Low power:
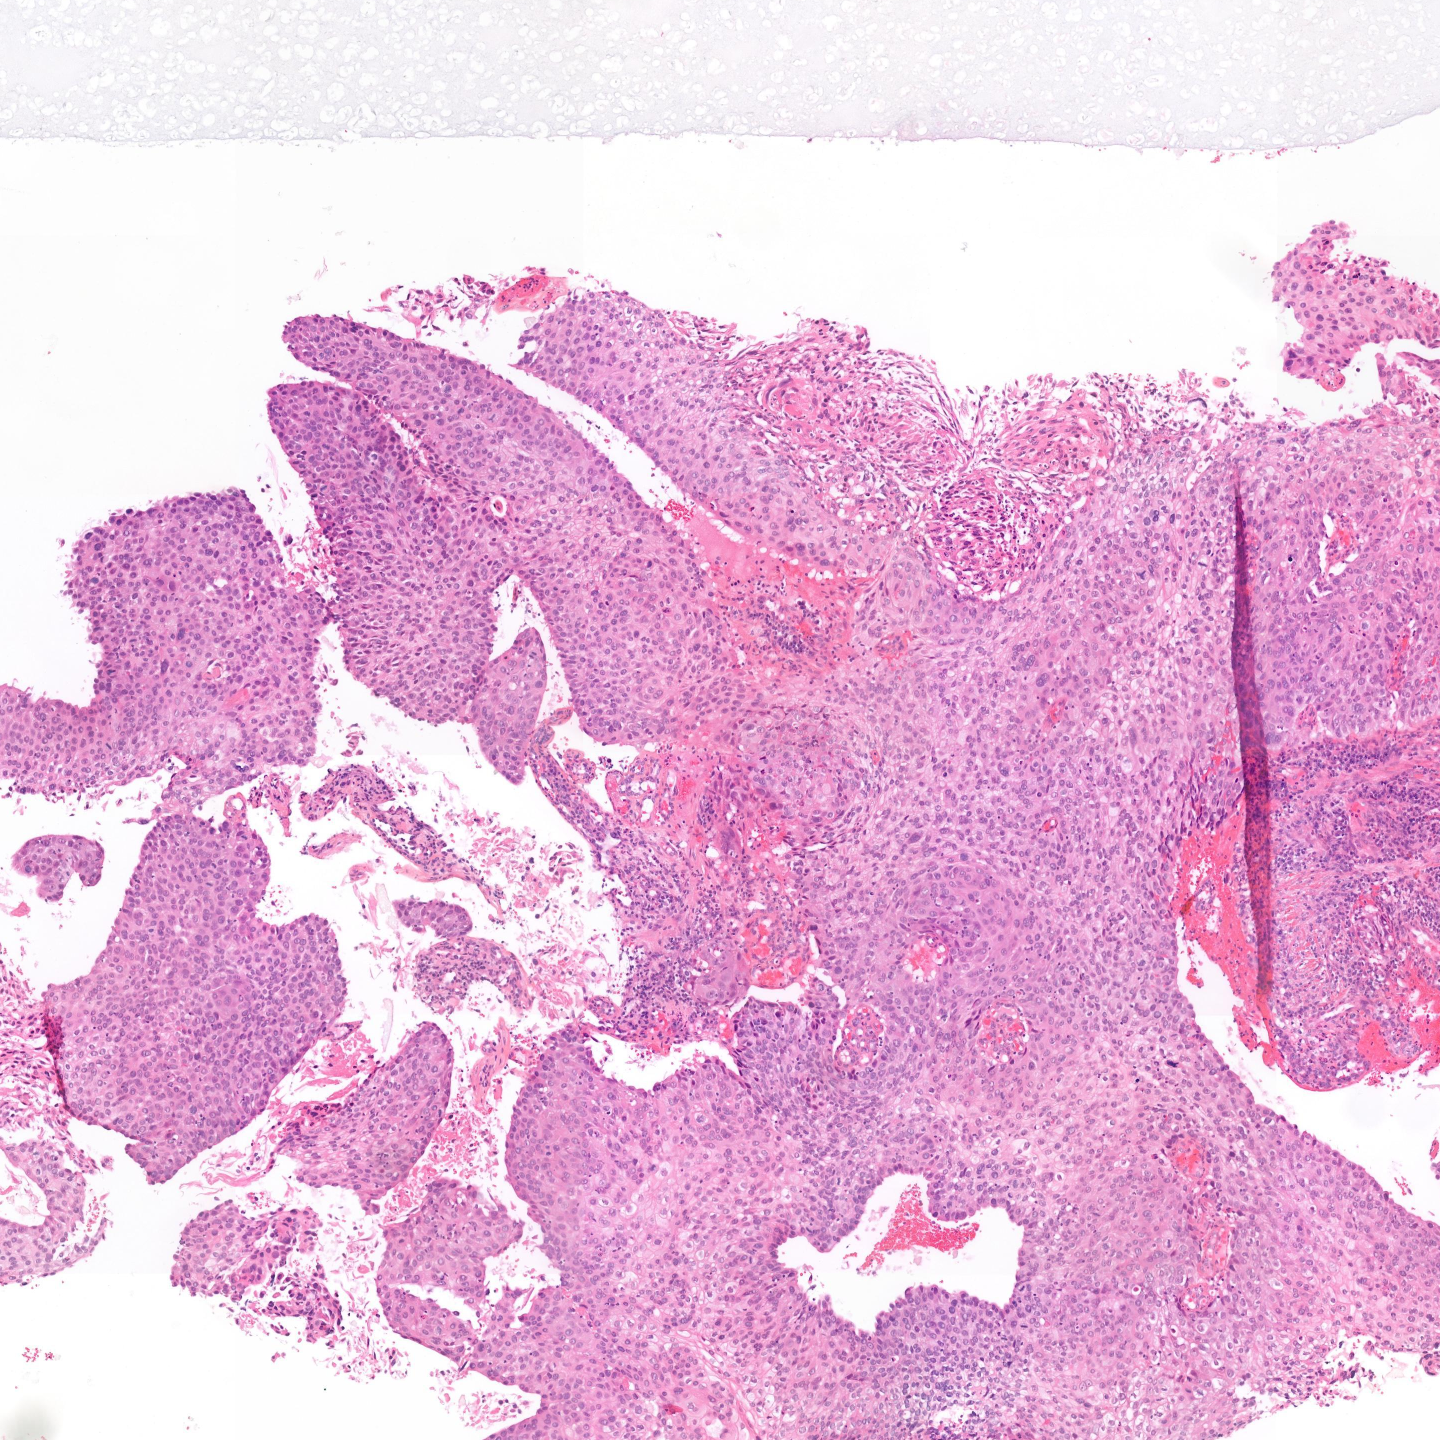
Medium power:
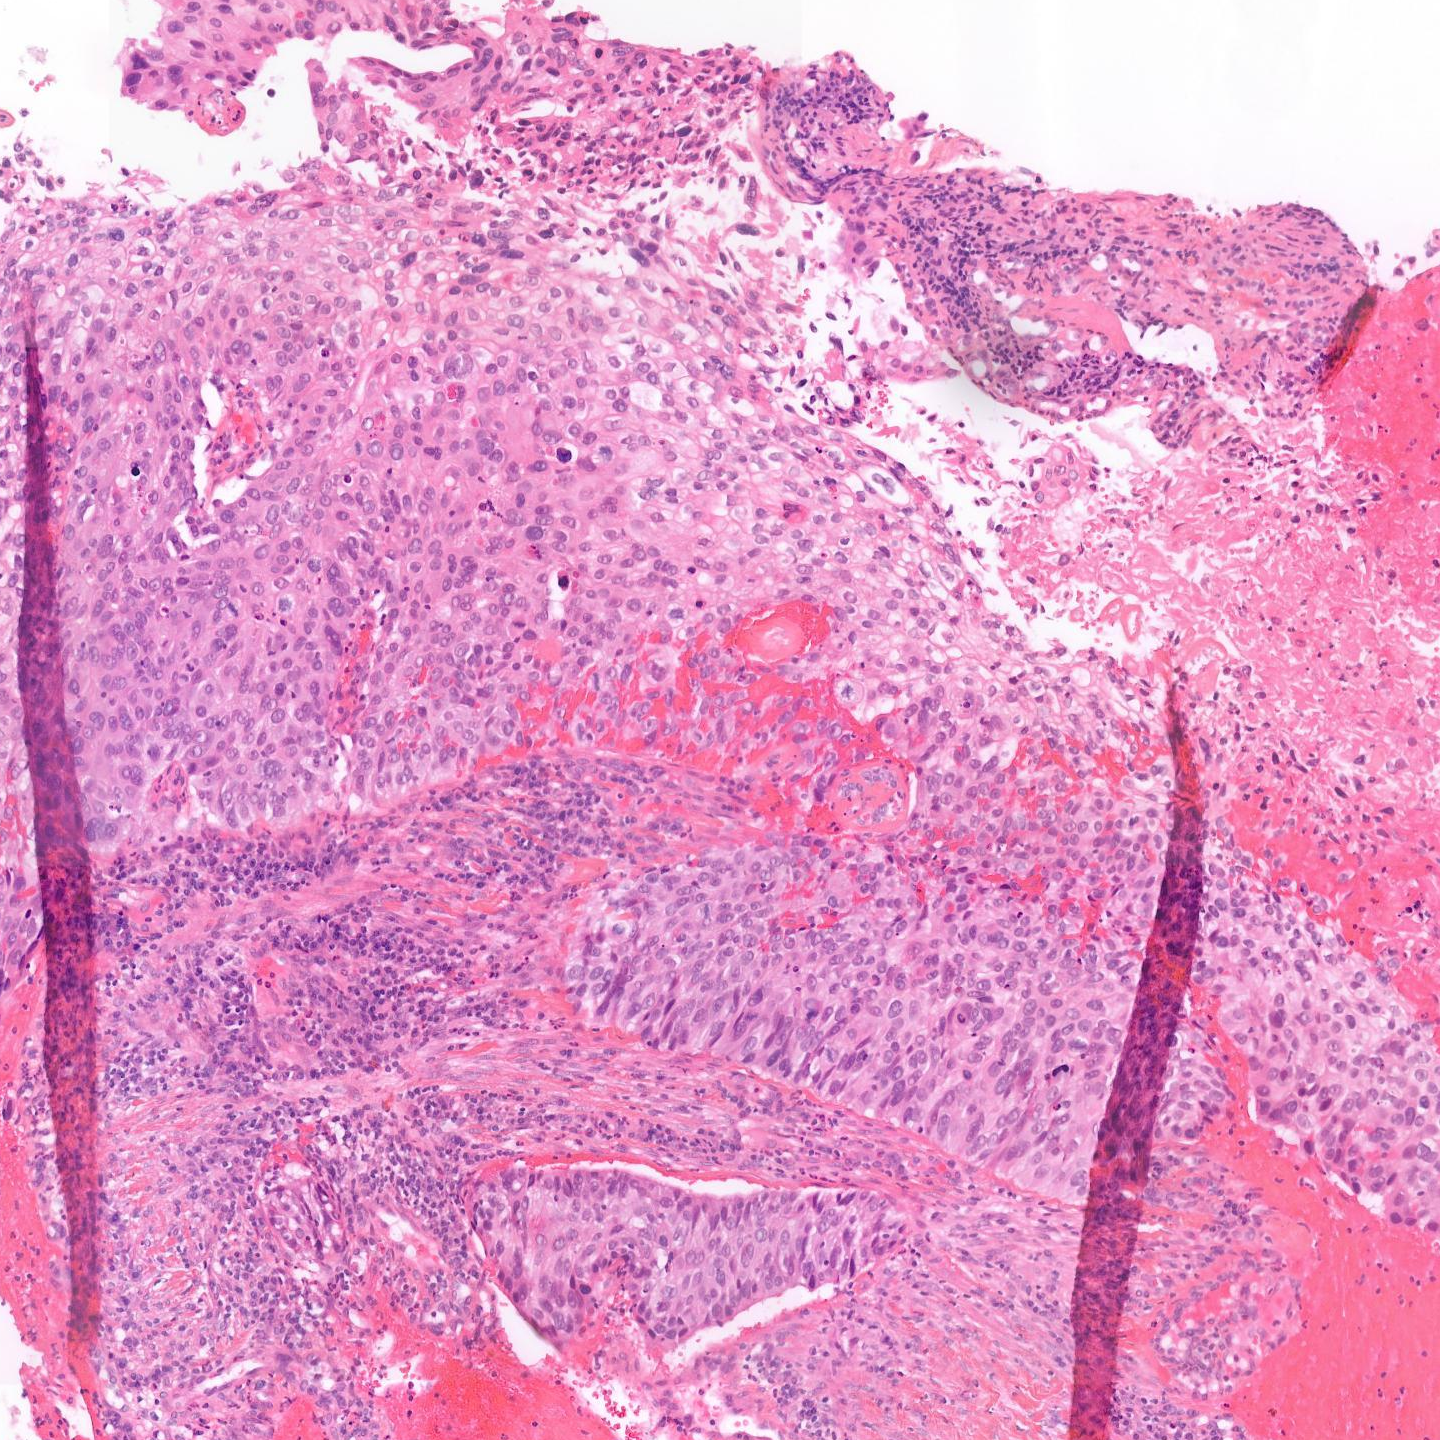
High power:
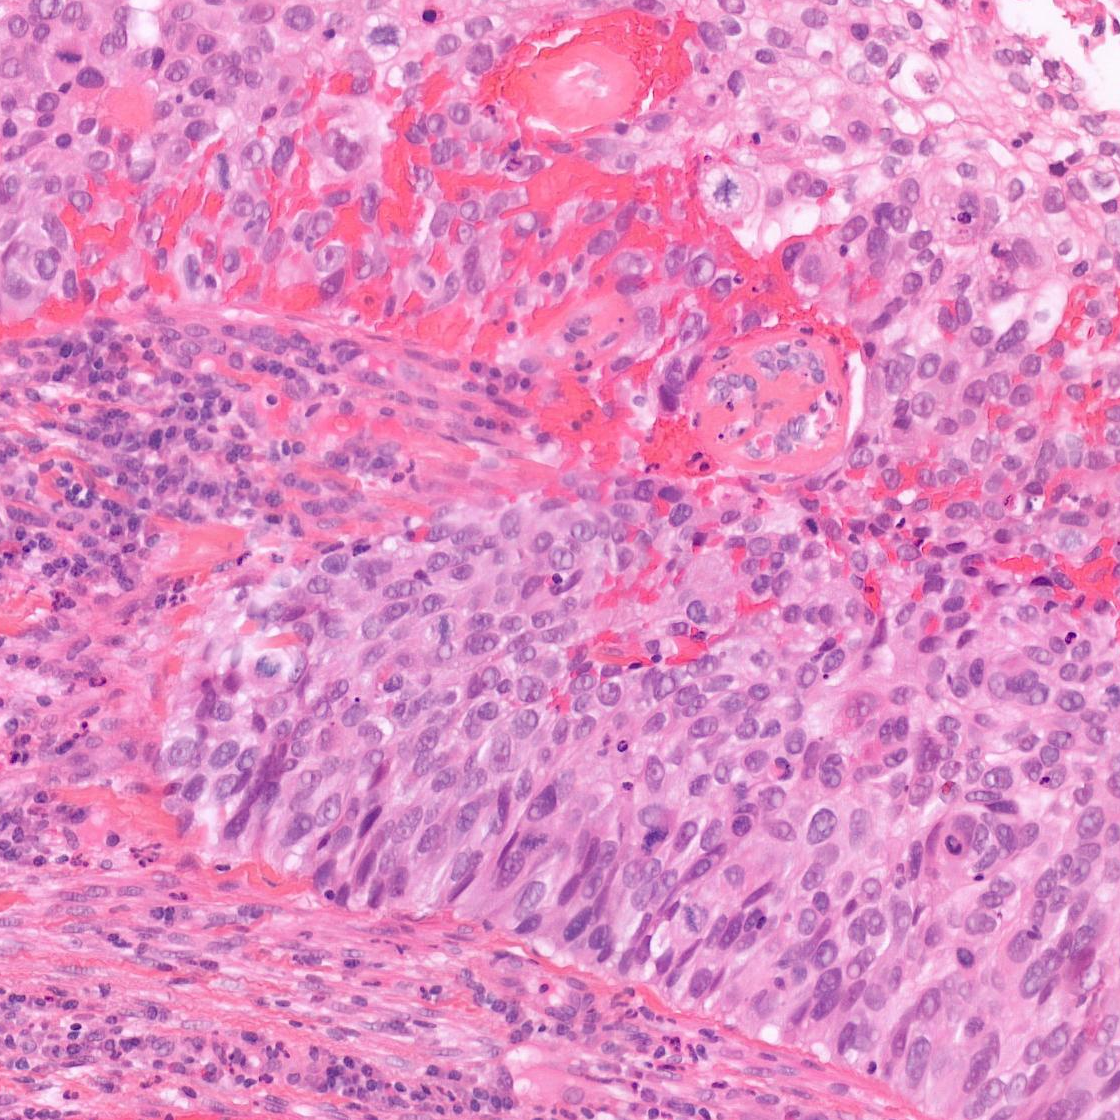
Biopsy of the uterine cervix.
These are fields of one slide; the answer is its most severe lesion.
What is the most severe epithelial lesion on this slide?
Slide grade: invasive squamous carcinoma.